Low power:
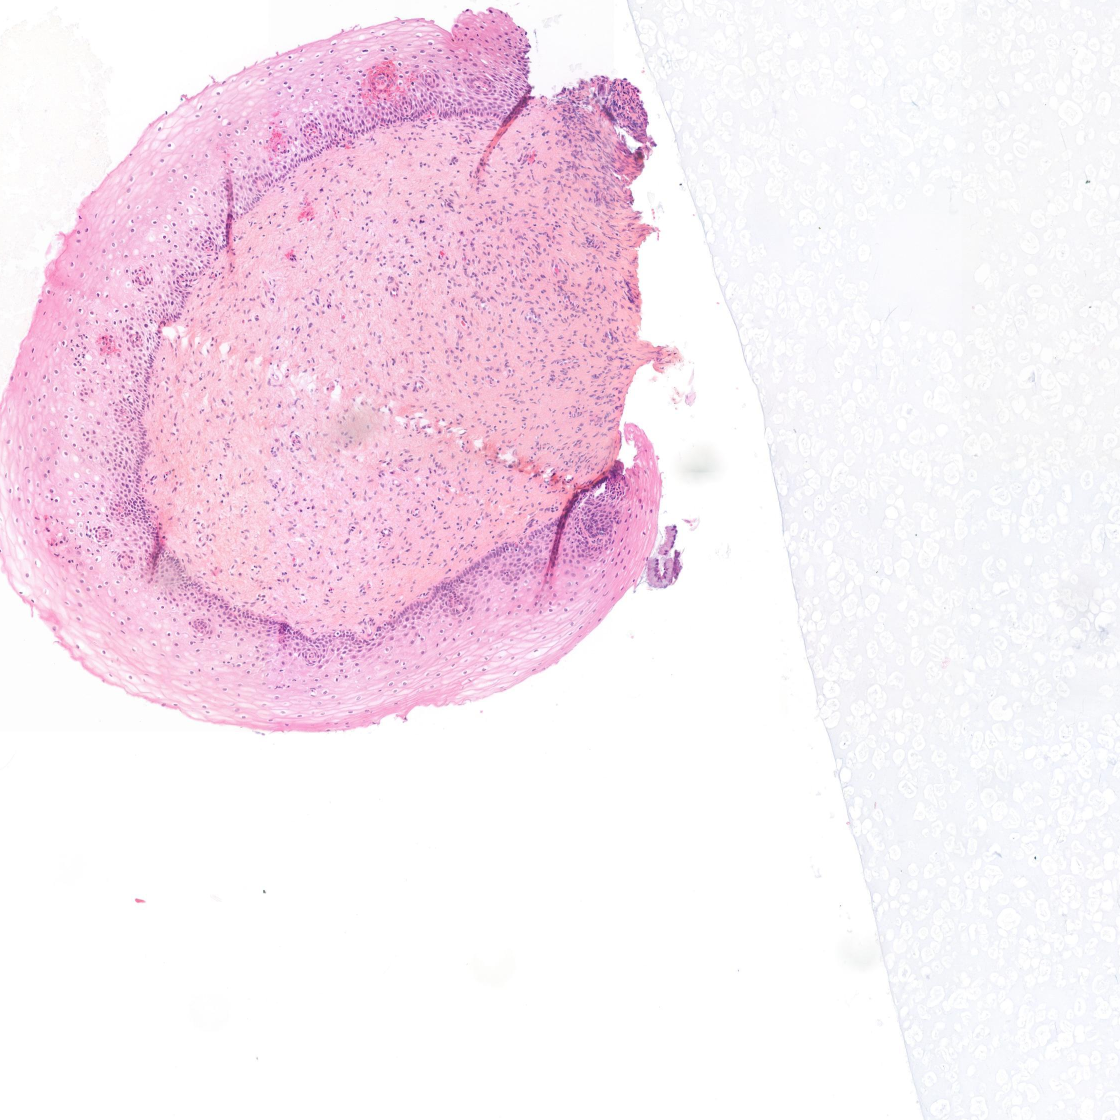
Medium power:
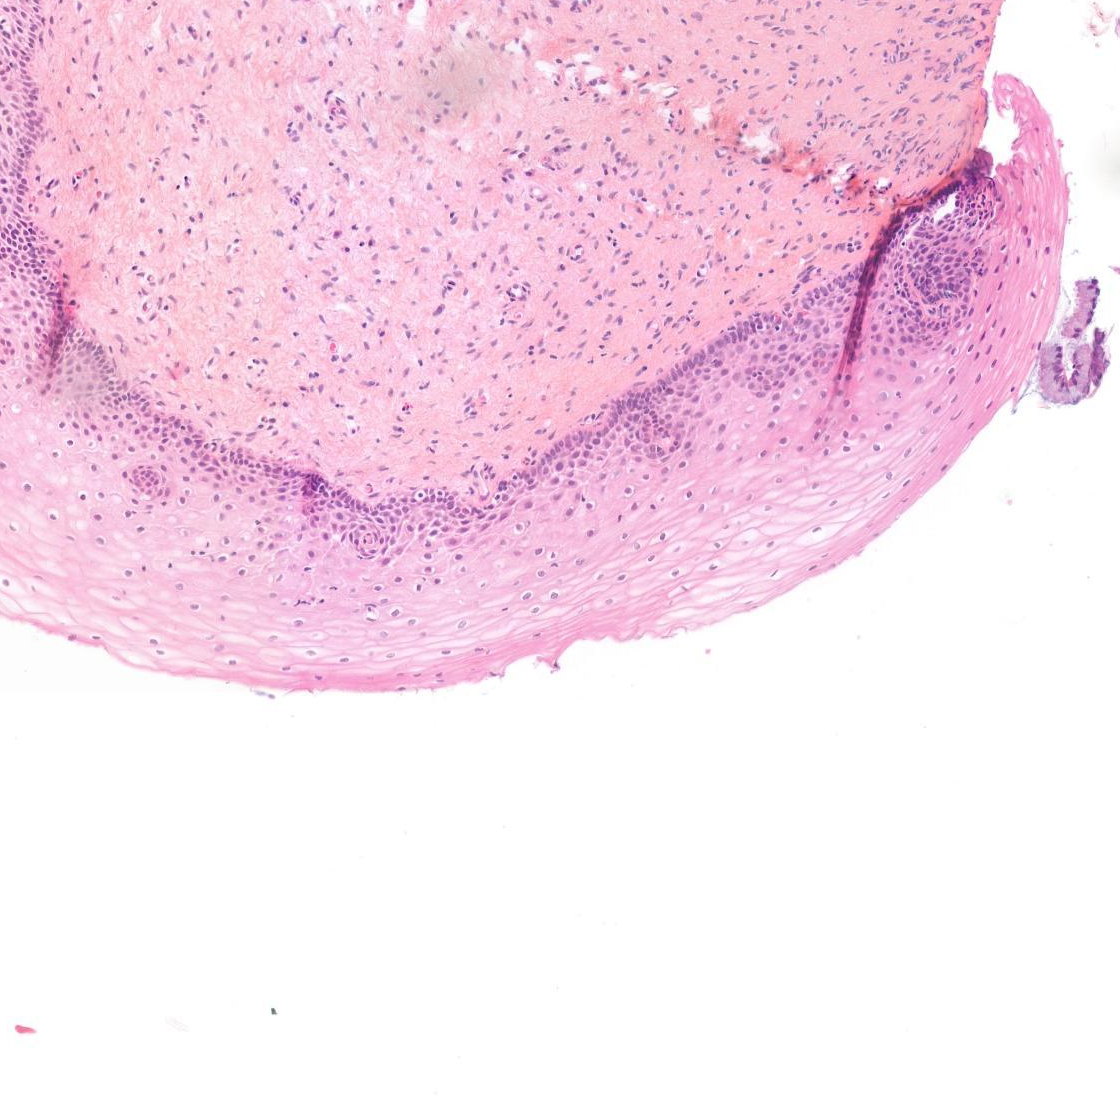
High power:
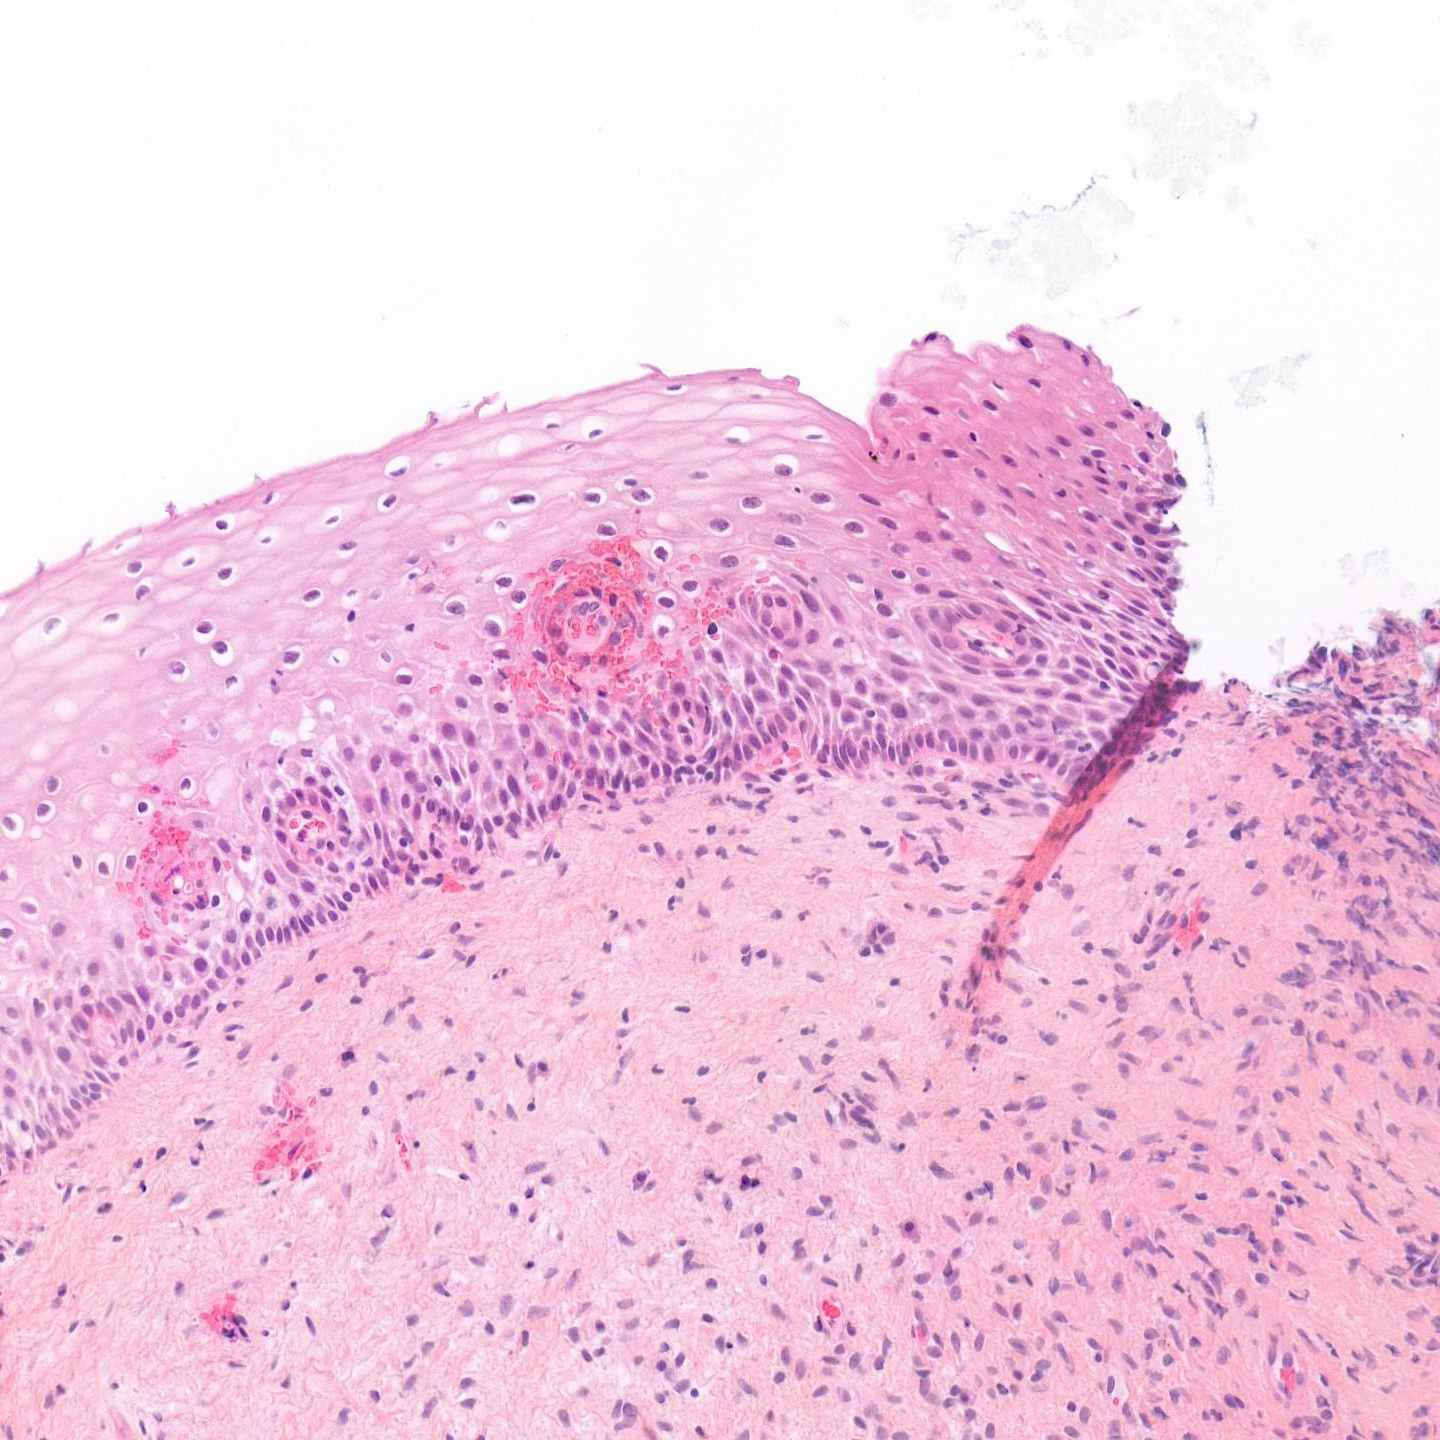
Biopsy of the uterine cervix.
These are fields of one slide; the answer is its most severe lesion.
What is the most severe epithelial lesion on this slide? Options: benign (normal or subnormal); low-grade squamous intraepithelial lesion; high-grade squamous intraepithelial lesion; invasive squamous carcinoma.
Benign (normal or subnormal).